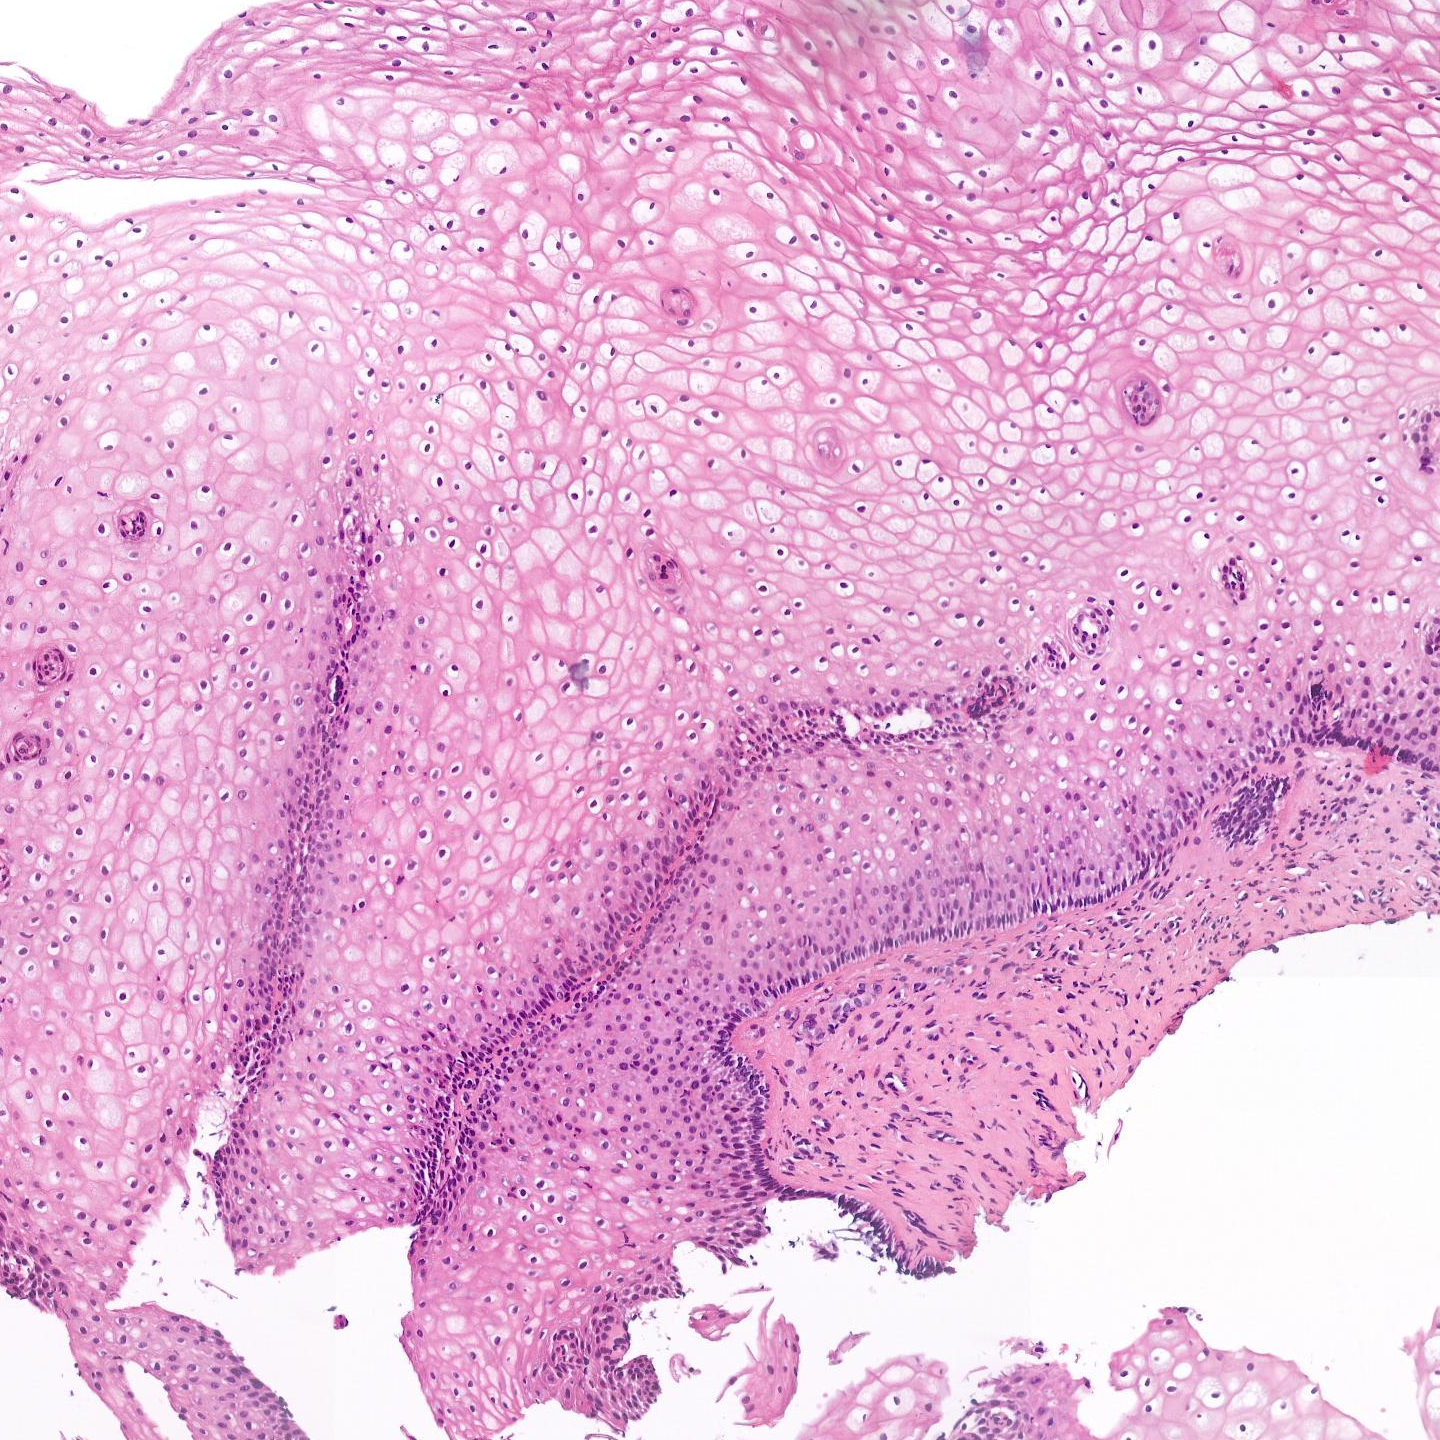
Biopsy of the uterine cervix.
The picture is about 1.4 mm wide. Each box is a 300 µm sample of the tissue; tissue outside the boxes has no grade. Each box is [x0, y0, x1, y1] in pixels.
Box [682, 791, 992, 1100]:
Benign.
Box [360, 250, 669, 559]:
Benign.
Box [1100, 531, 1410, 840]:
Benign.
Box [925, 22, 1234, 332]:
Benign.